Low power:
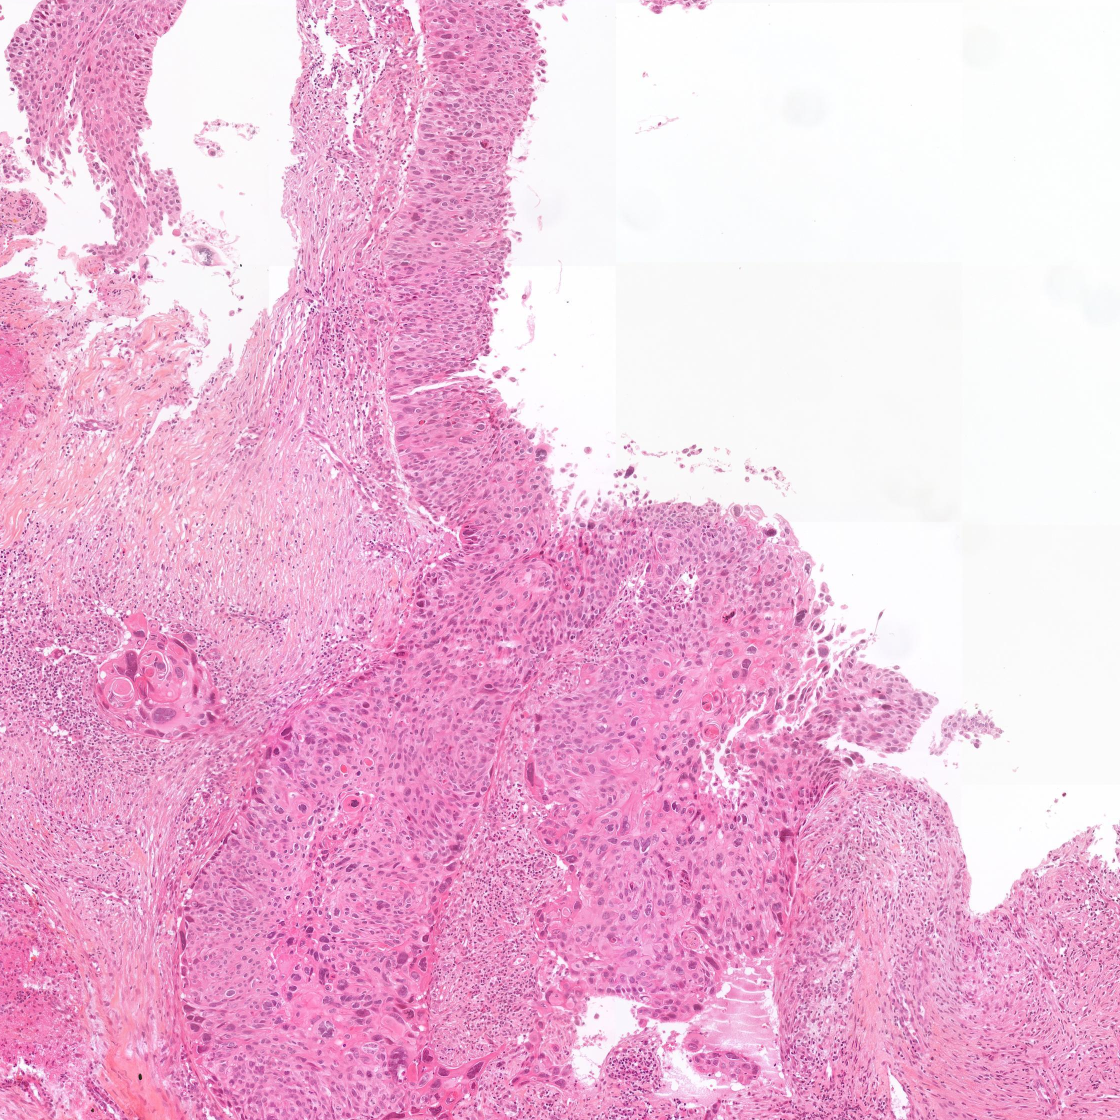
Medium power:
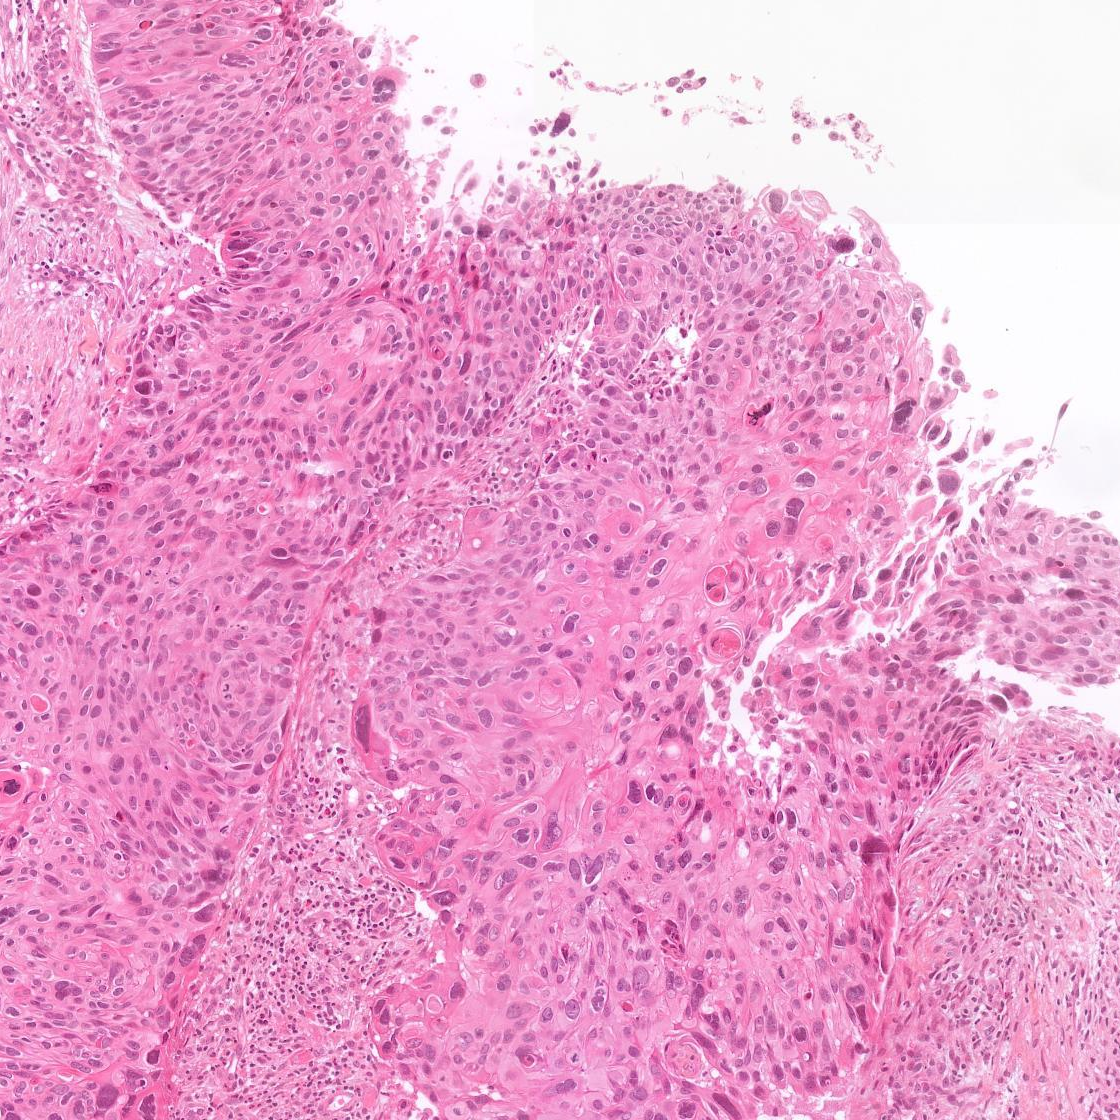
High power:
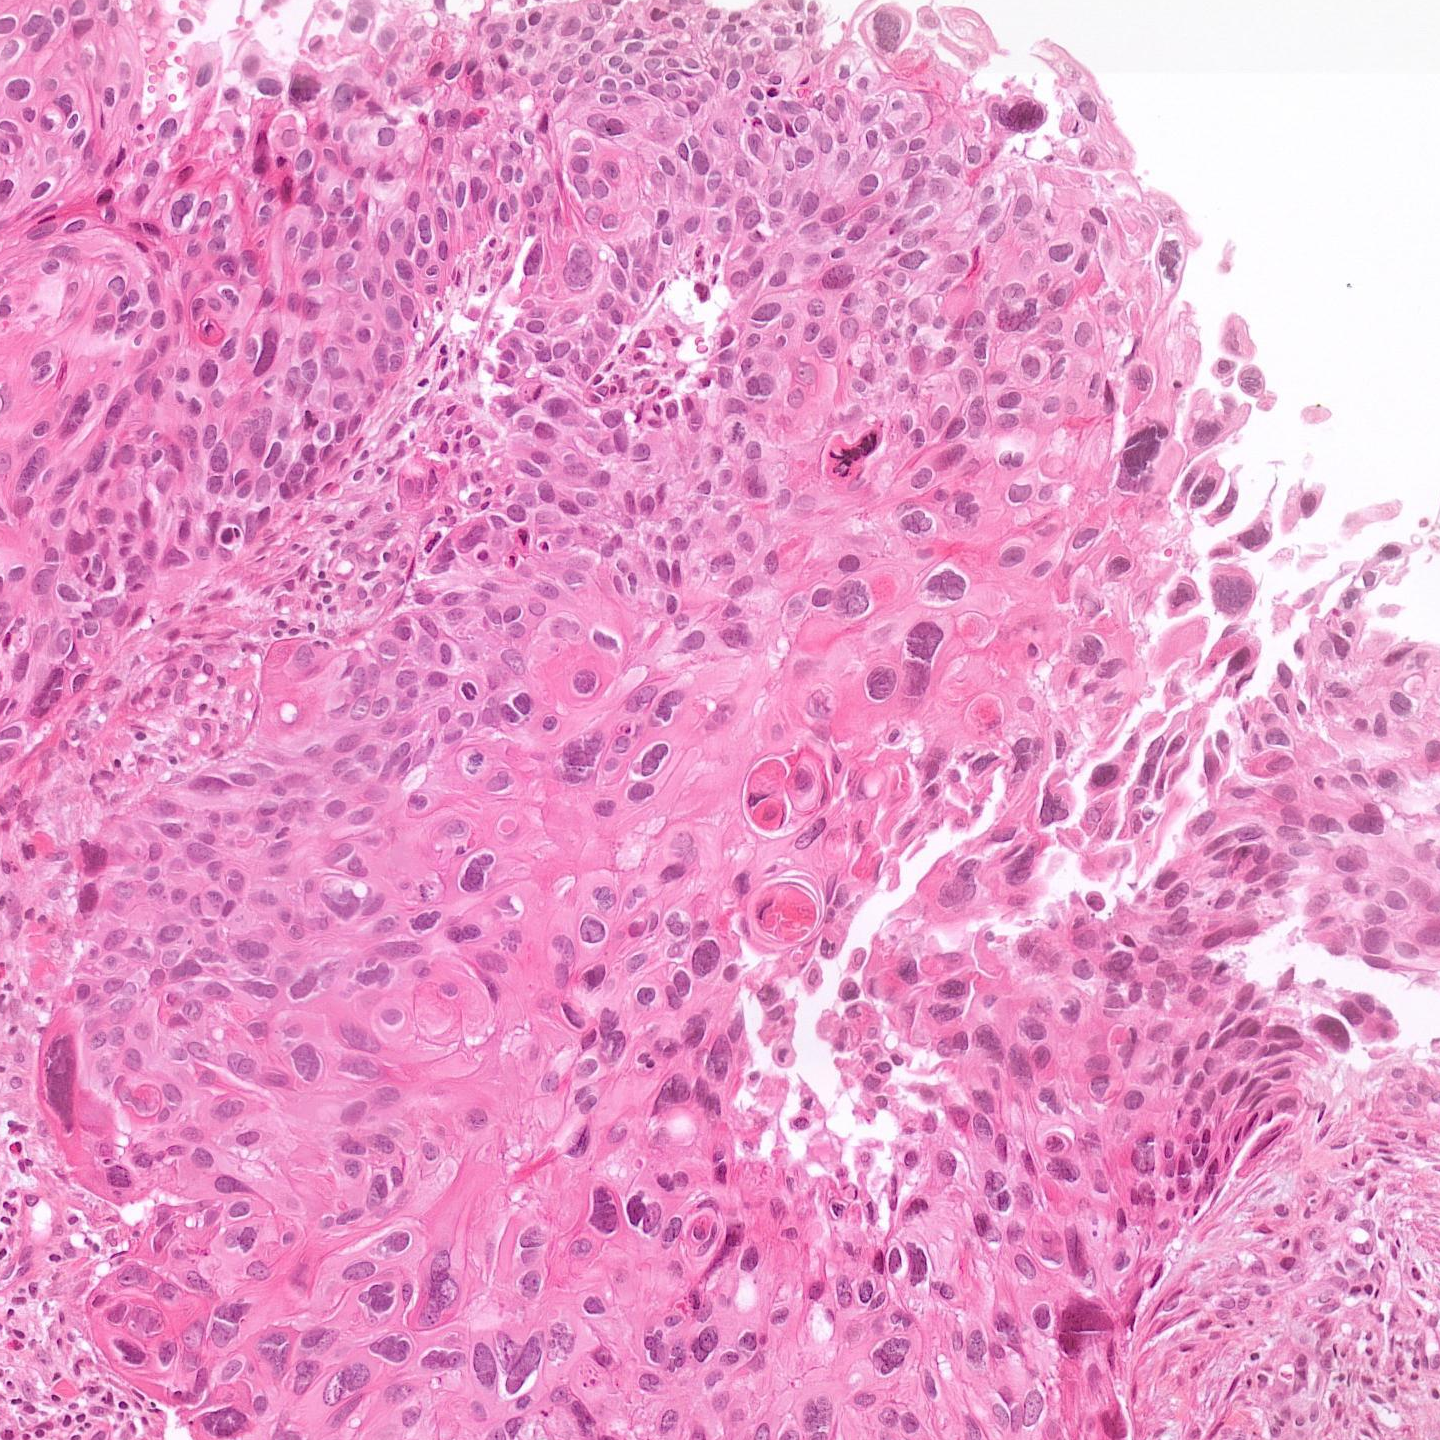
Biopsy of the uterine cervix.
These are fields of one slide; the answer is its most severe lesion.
Slide grade: invasive squamous carcinoma.